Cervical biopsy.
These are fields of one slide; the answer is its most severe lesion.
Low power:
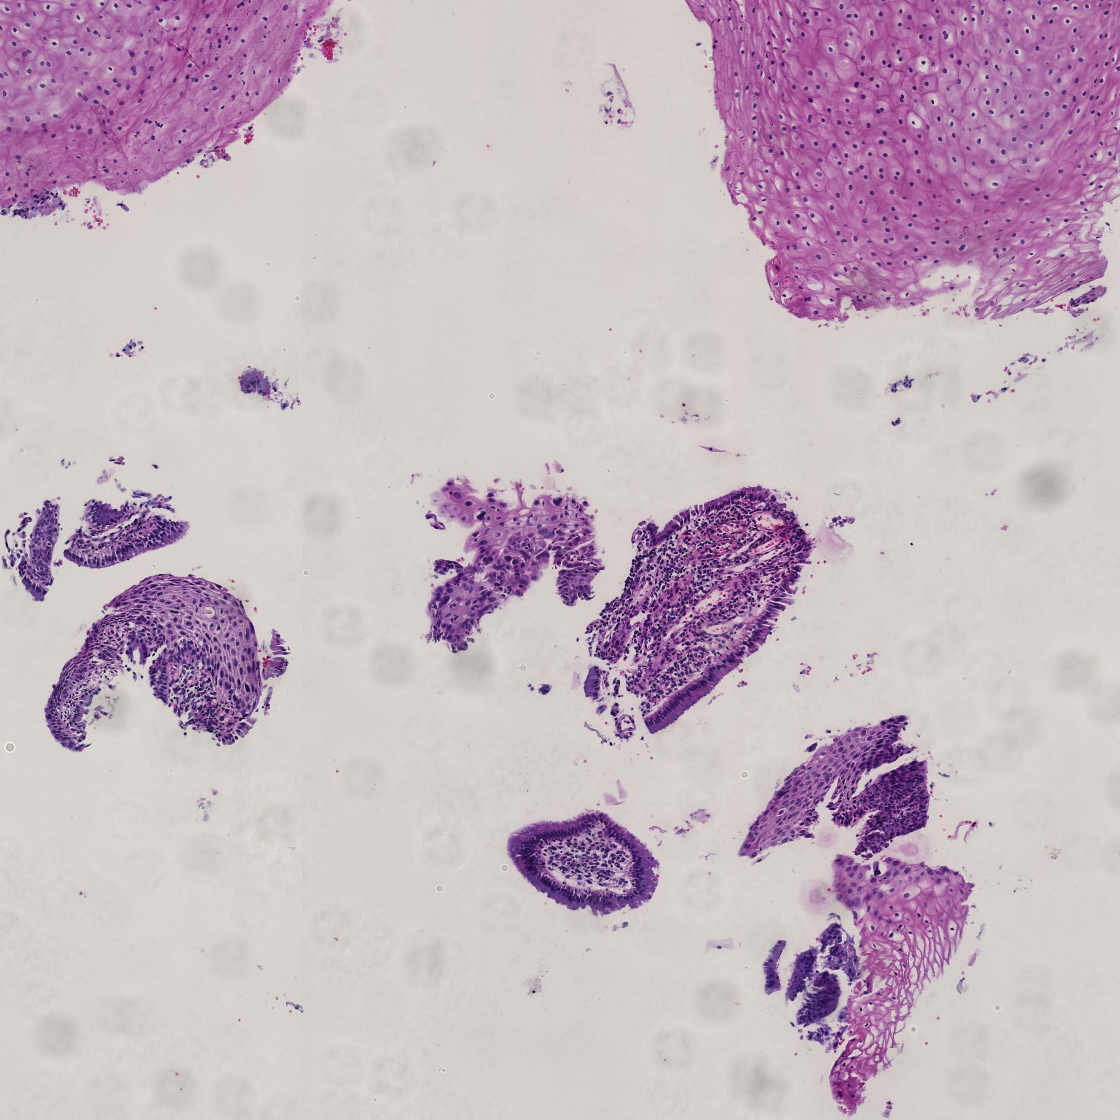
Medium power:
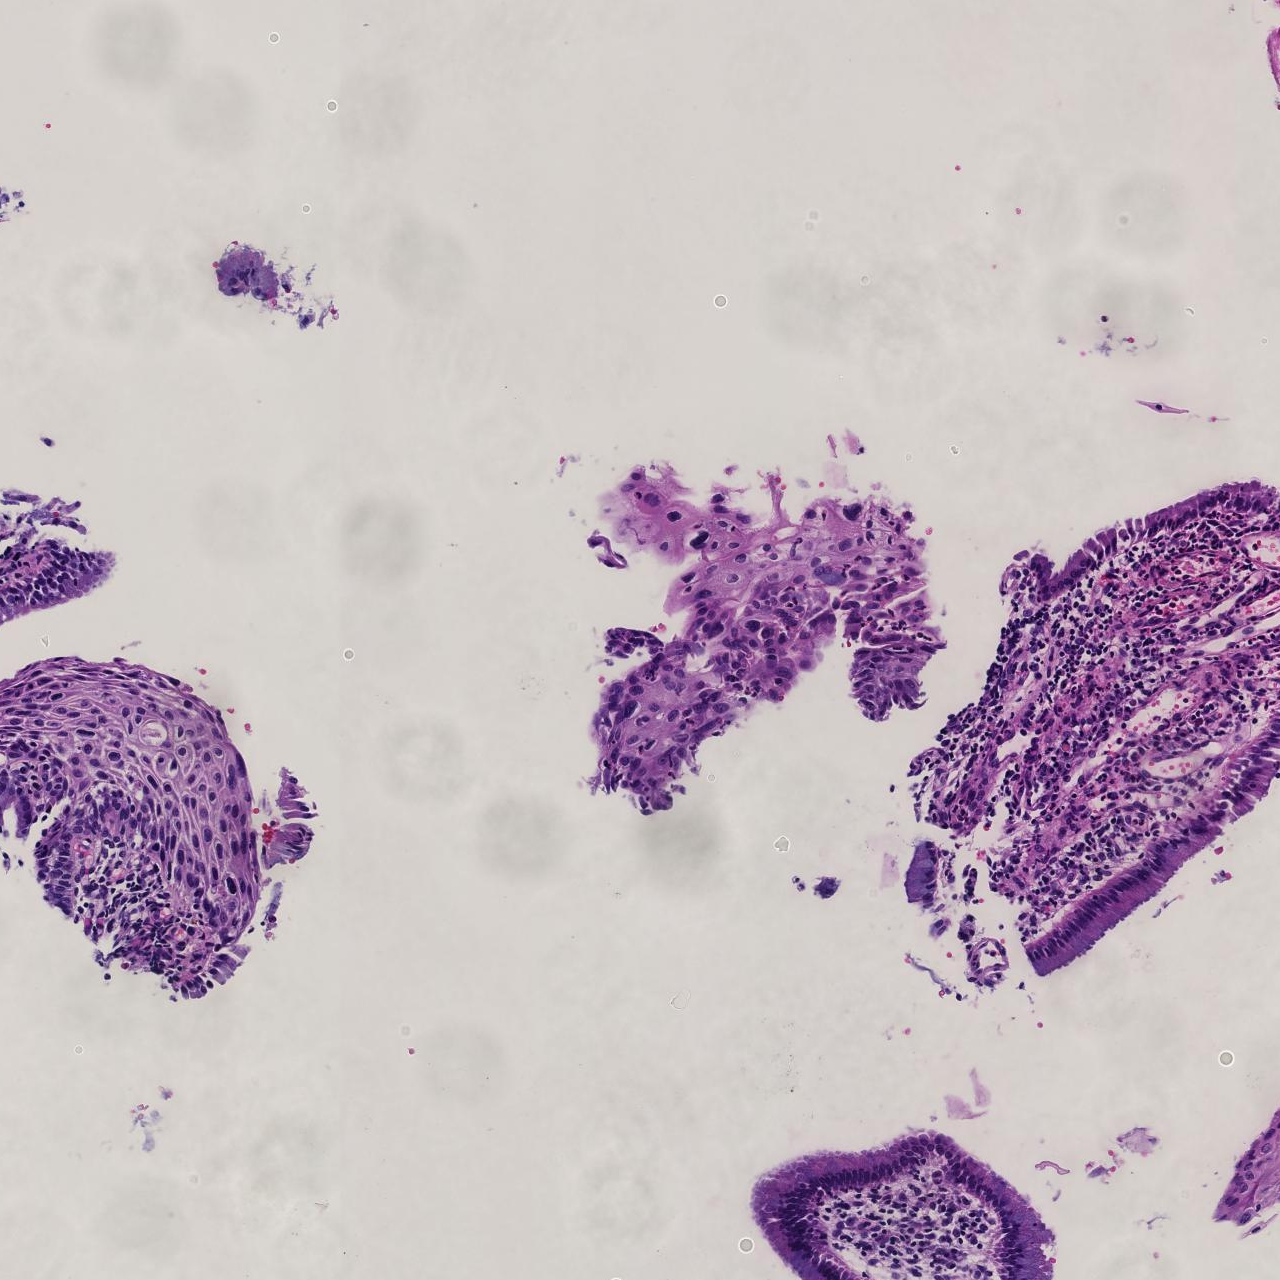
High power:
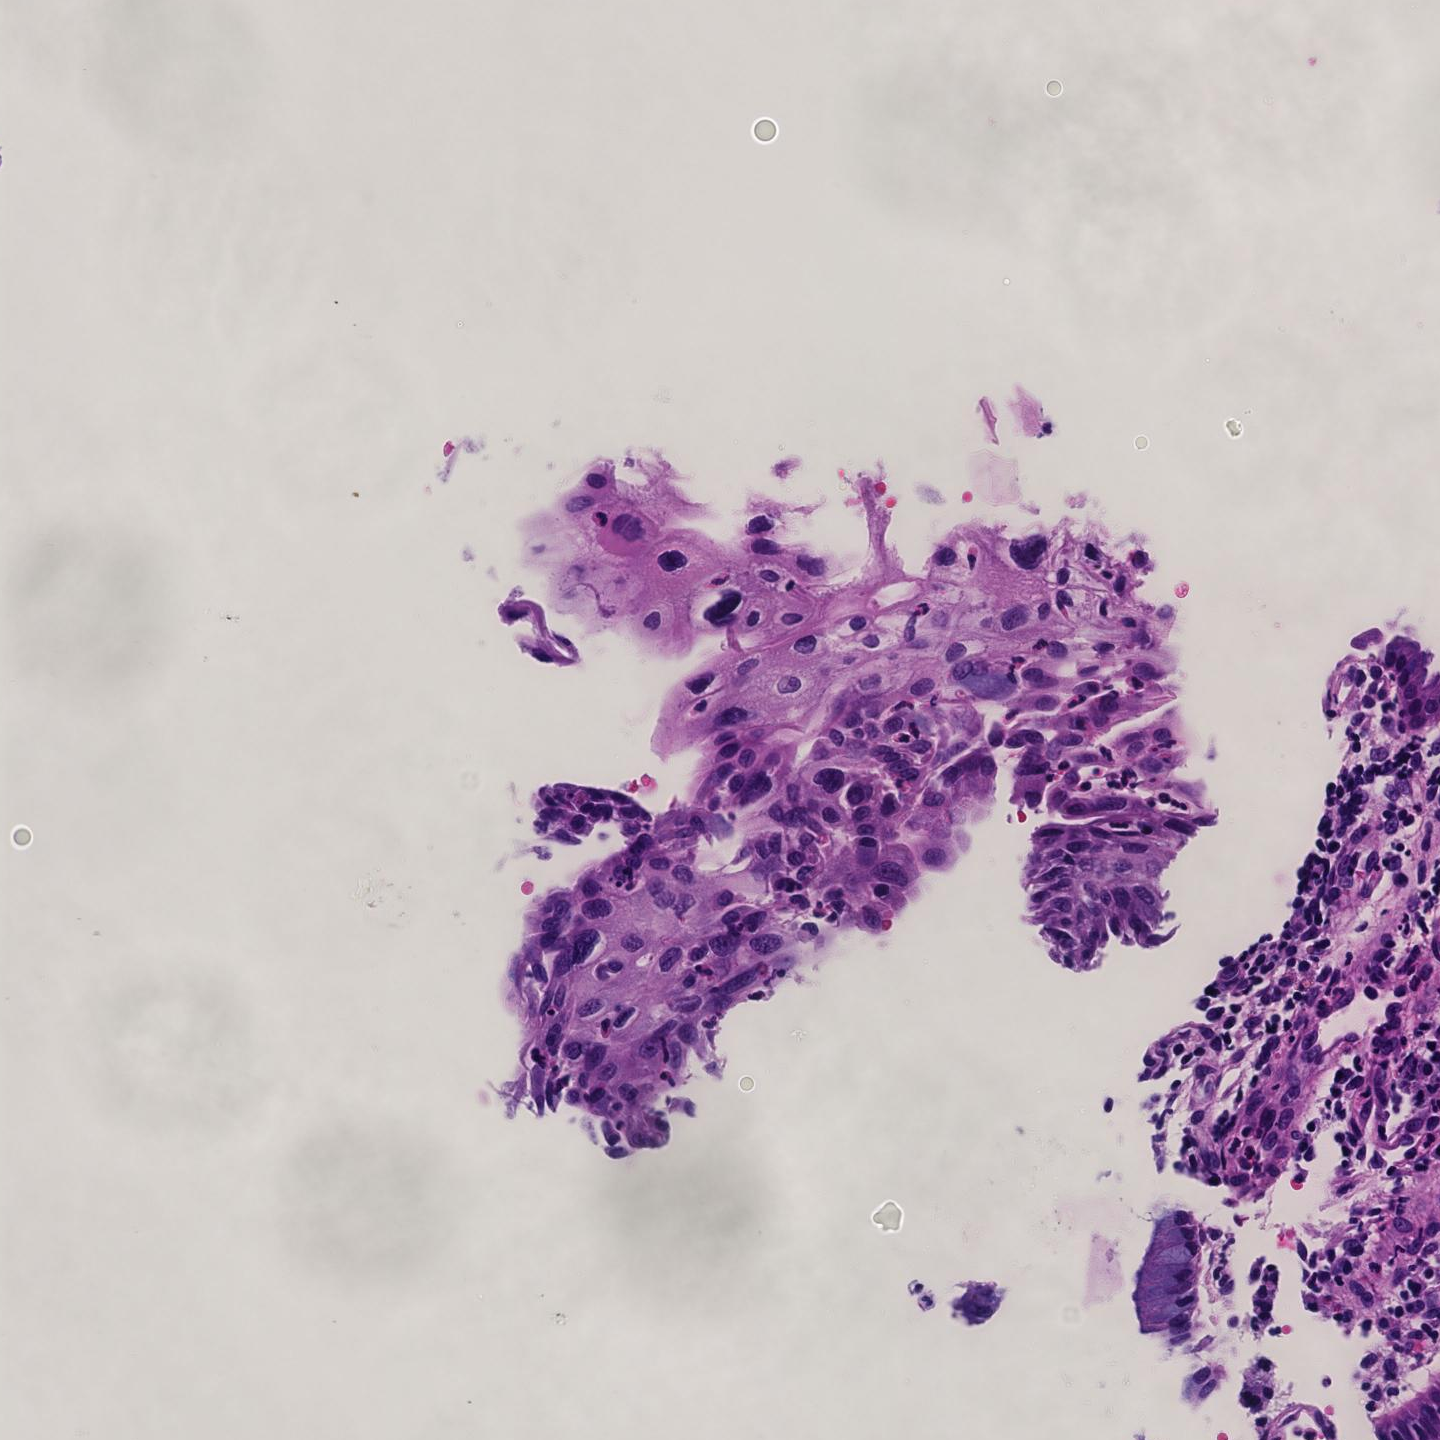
Most severe finding on the slide: HSIL (high-grade squamous intraepithelial lesion).